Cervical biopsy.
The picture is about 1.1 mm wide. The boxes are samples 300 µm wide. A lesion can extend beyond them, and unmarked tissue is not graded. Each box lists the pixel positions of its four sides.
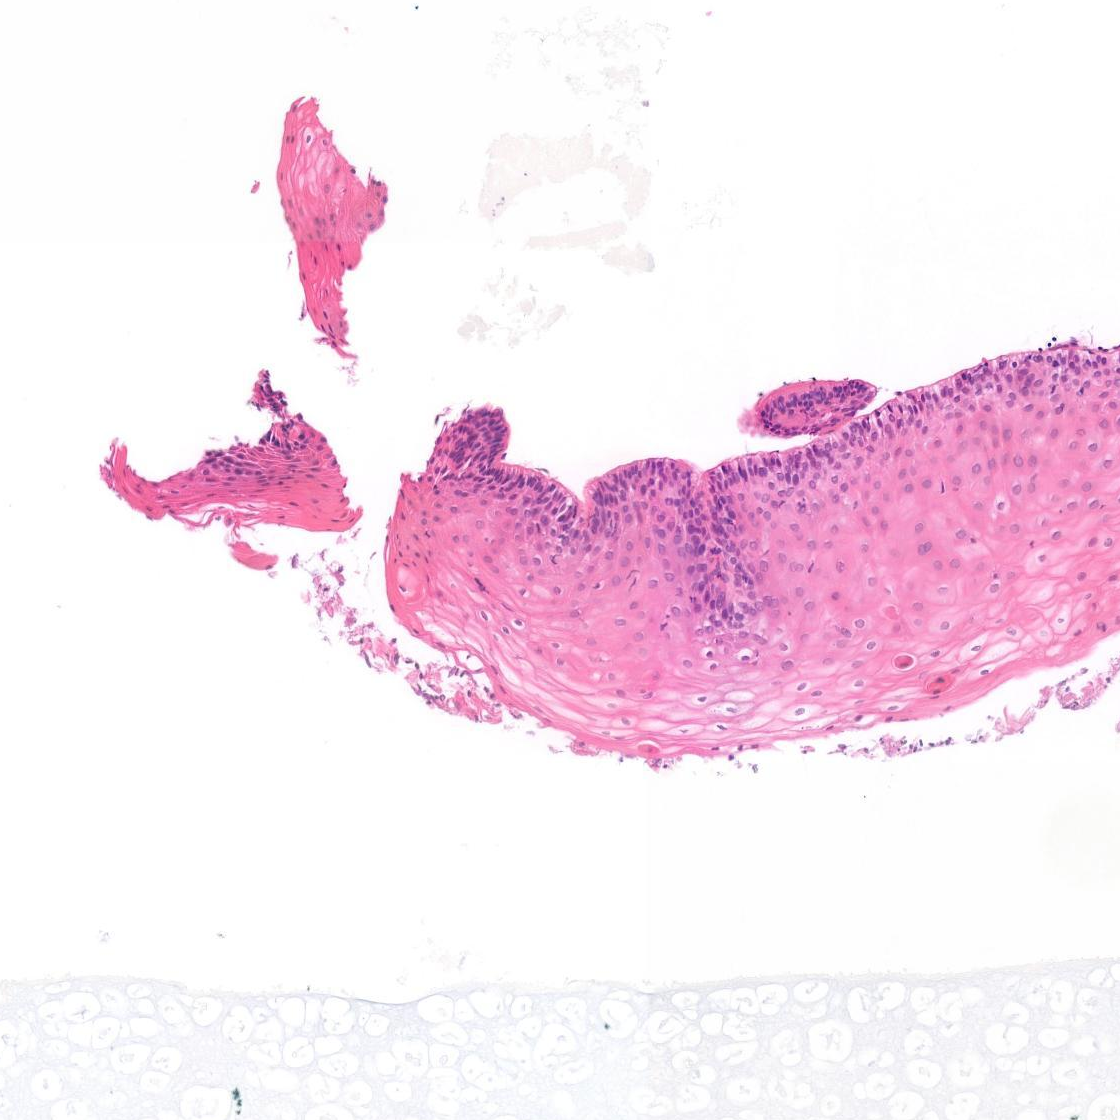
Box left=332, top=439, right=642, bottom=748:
Benign (normal or subnormal).
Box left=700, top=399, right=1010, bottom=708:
Benign (normal or subnormal).